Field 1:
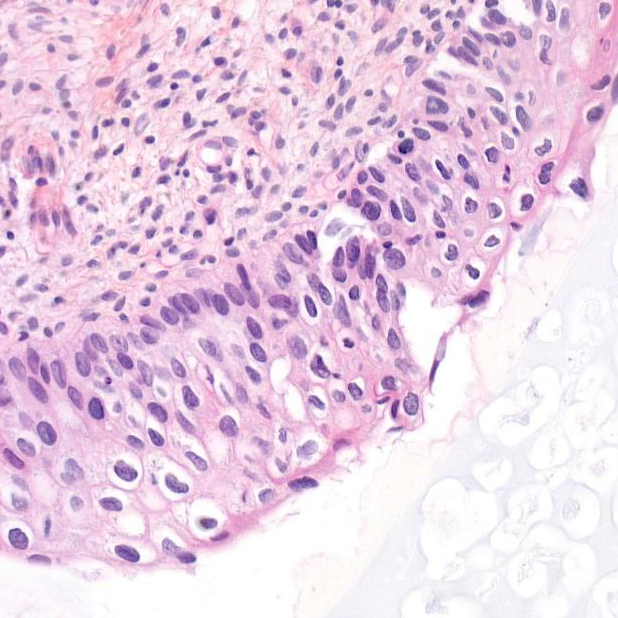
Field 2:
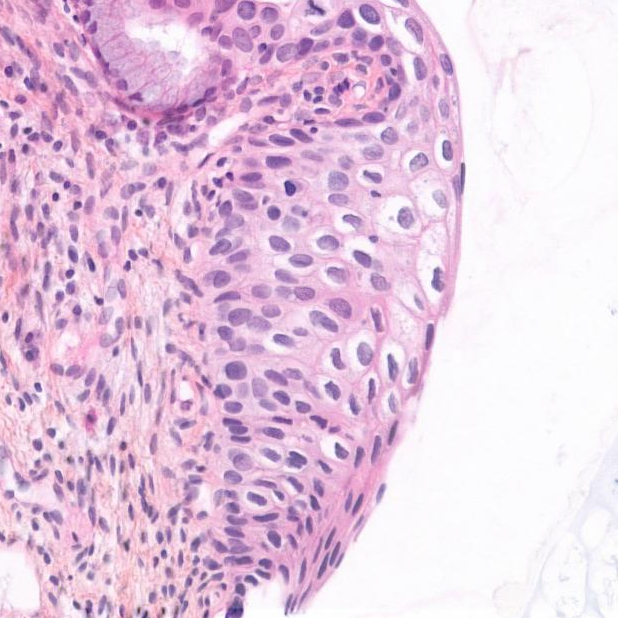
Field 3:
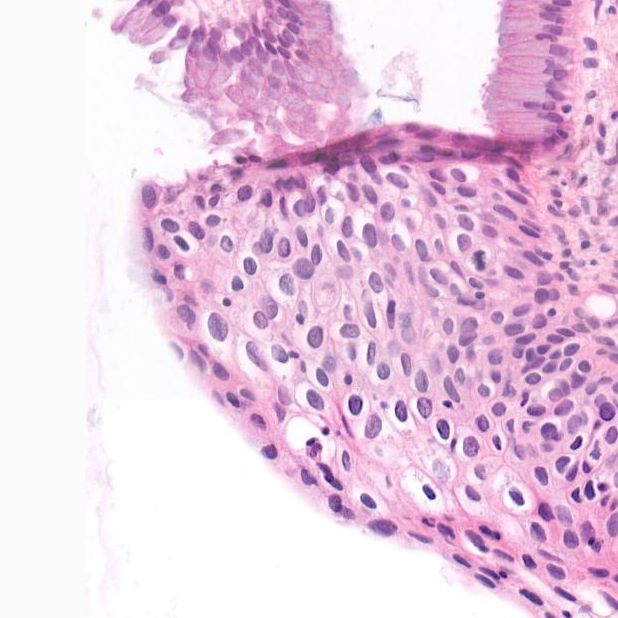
Biopsy of the uterine cervix.
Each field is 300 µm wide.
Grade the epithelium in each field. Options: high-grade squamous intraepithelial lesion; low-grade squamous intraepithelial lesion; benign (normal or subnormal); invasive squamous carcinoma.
Field 1: low-grade squamous intraepithelial lesion.
Field 2: low-grade squamous intraepithelial lesion.
Field 3: low-grade squamous intraepithelial lesion.